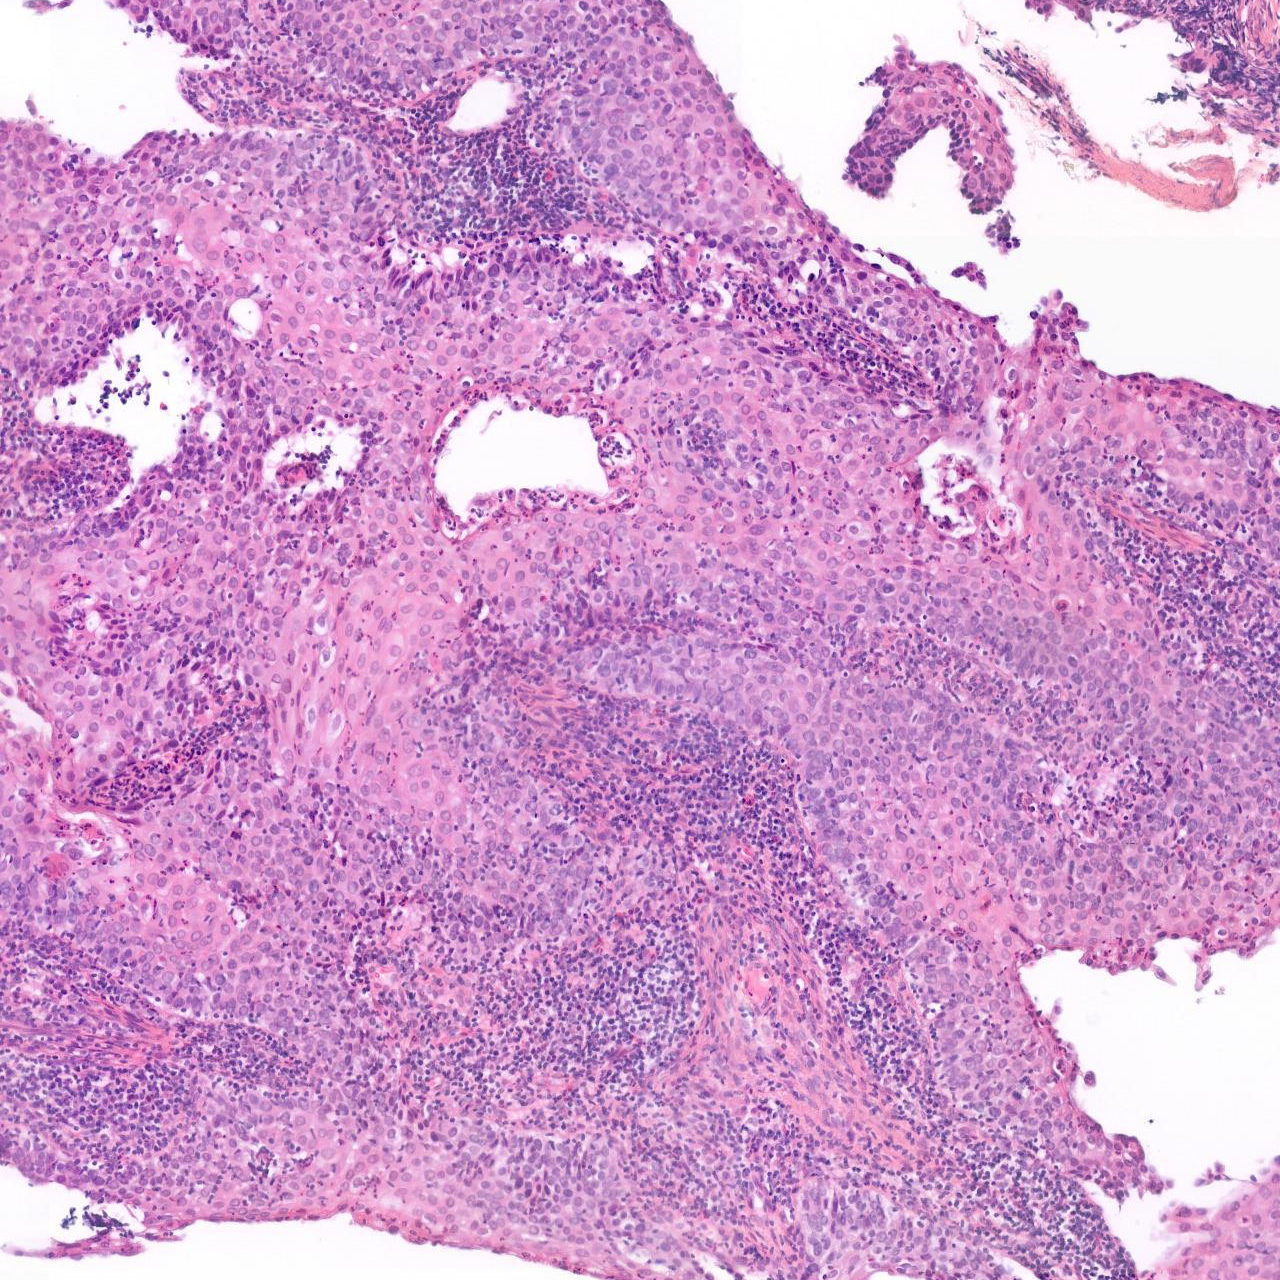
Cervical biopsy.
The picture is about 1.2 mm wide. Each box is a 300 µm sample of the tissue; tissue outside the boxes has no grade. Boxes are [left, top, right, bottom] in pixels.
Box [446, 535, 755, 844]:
Invasive squamous carcinoma.